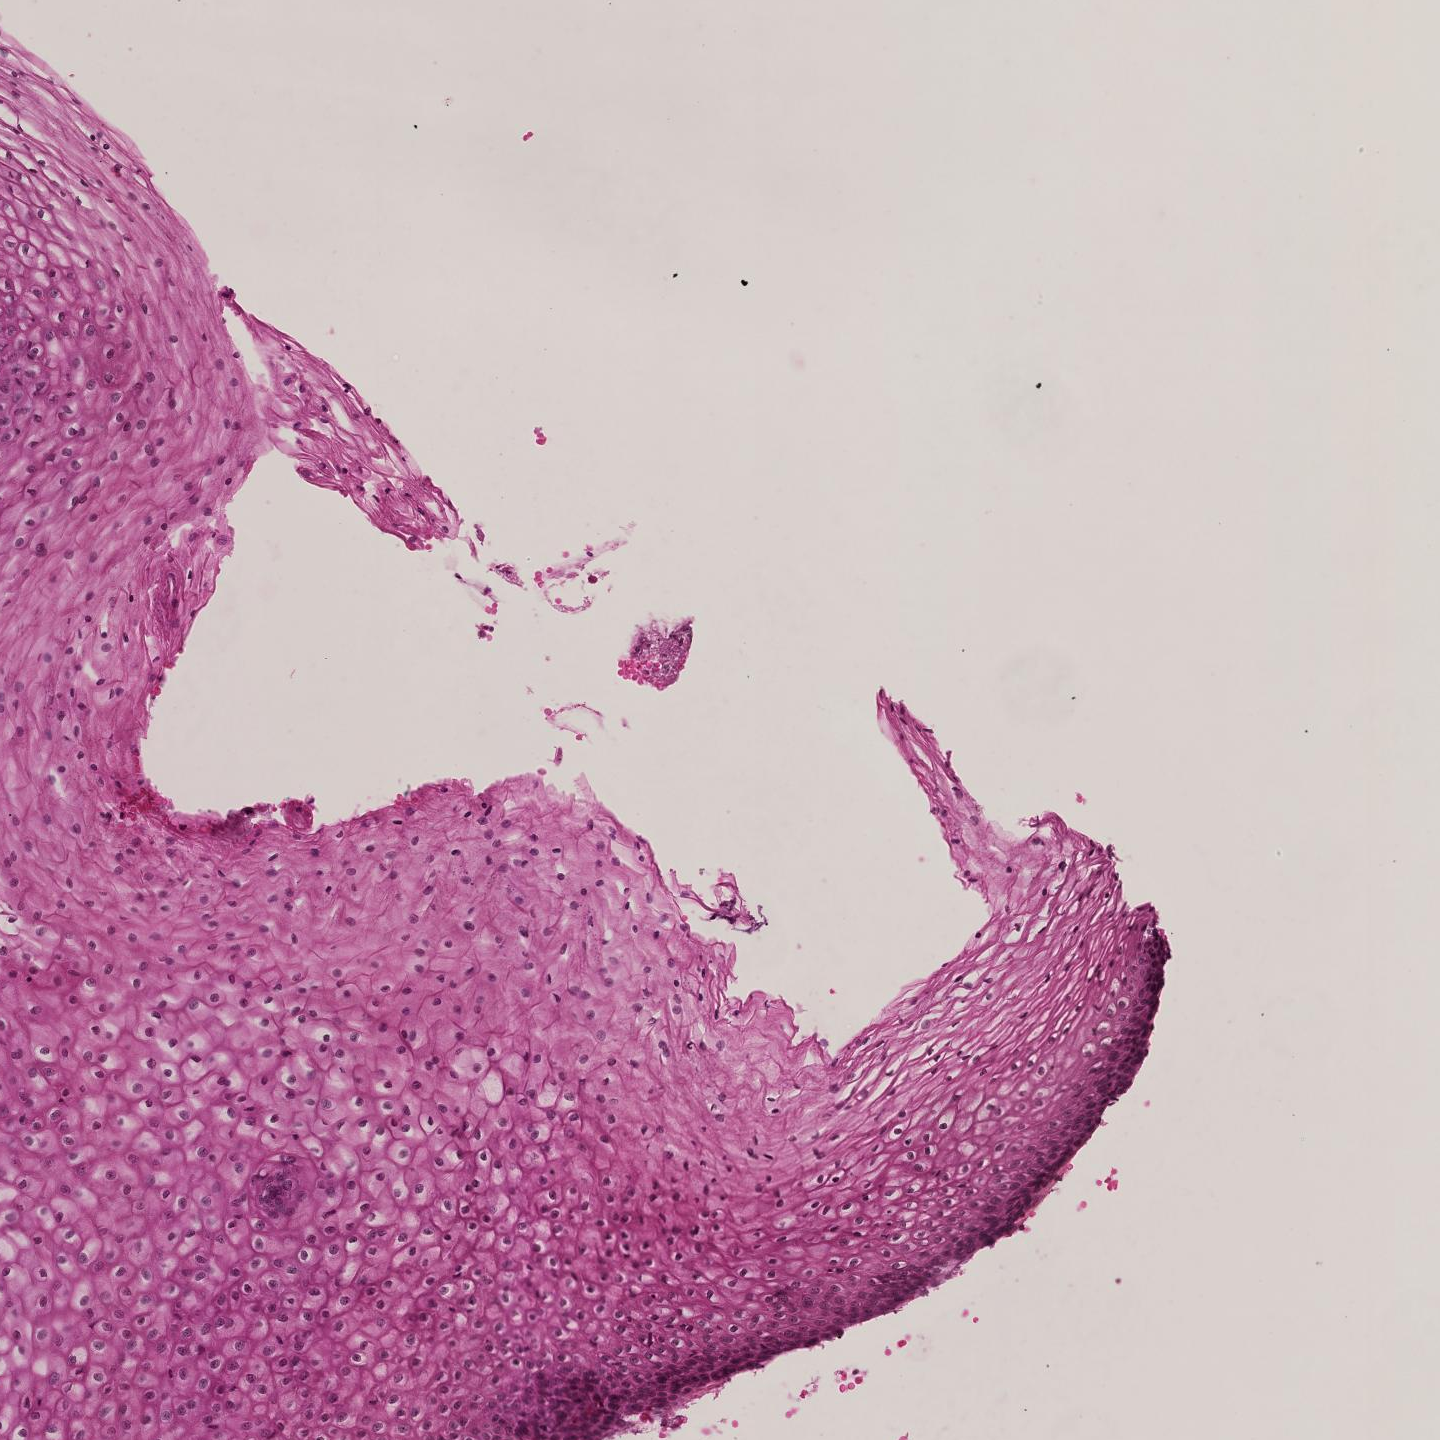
Cervical biopsy.
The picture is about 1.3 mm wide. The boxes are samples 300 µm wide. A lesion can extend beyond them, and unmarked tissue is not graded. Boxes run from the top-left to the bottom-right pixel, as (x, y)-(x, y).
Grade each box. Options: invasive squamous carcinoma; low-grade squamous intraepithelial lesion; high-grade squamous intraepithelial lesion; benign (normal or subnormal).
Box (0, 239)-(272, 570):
Benign (normal or subnormal).
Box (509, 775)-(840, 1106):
Benign (normal or subnormal).